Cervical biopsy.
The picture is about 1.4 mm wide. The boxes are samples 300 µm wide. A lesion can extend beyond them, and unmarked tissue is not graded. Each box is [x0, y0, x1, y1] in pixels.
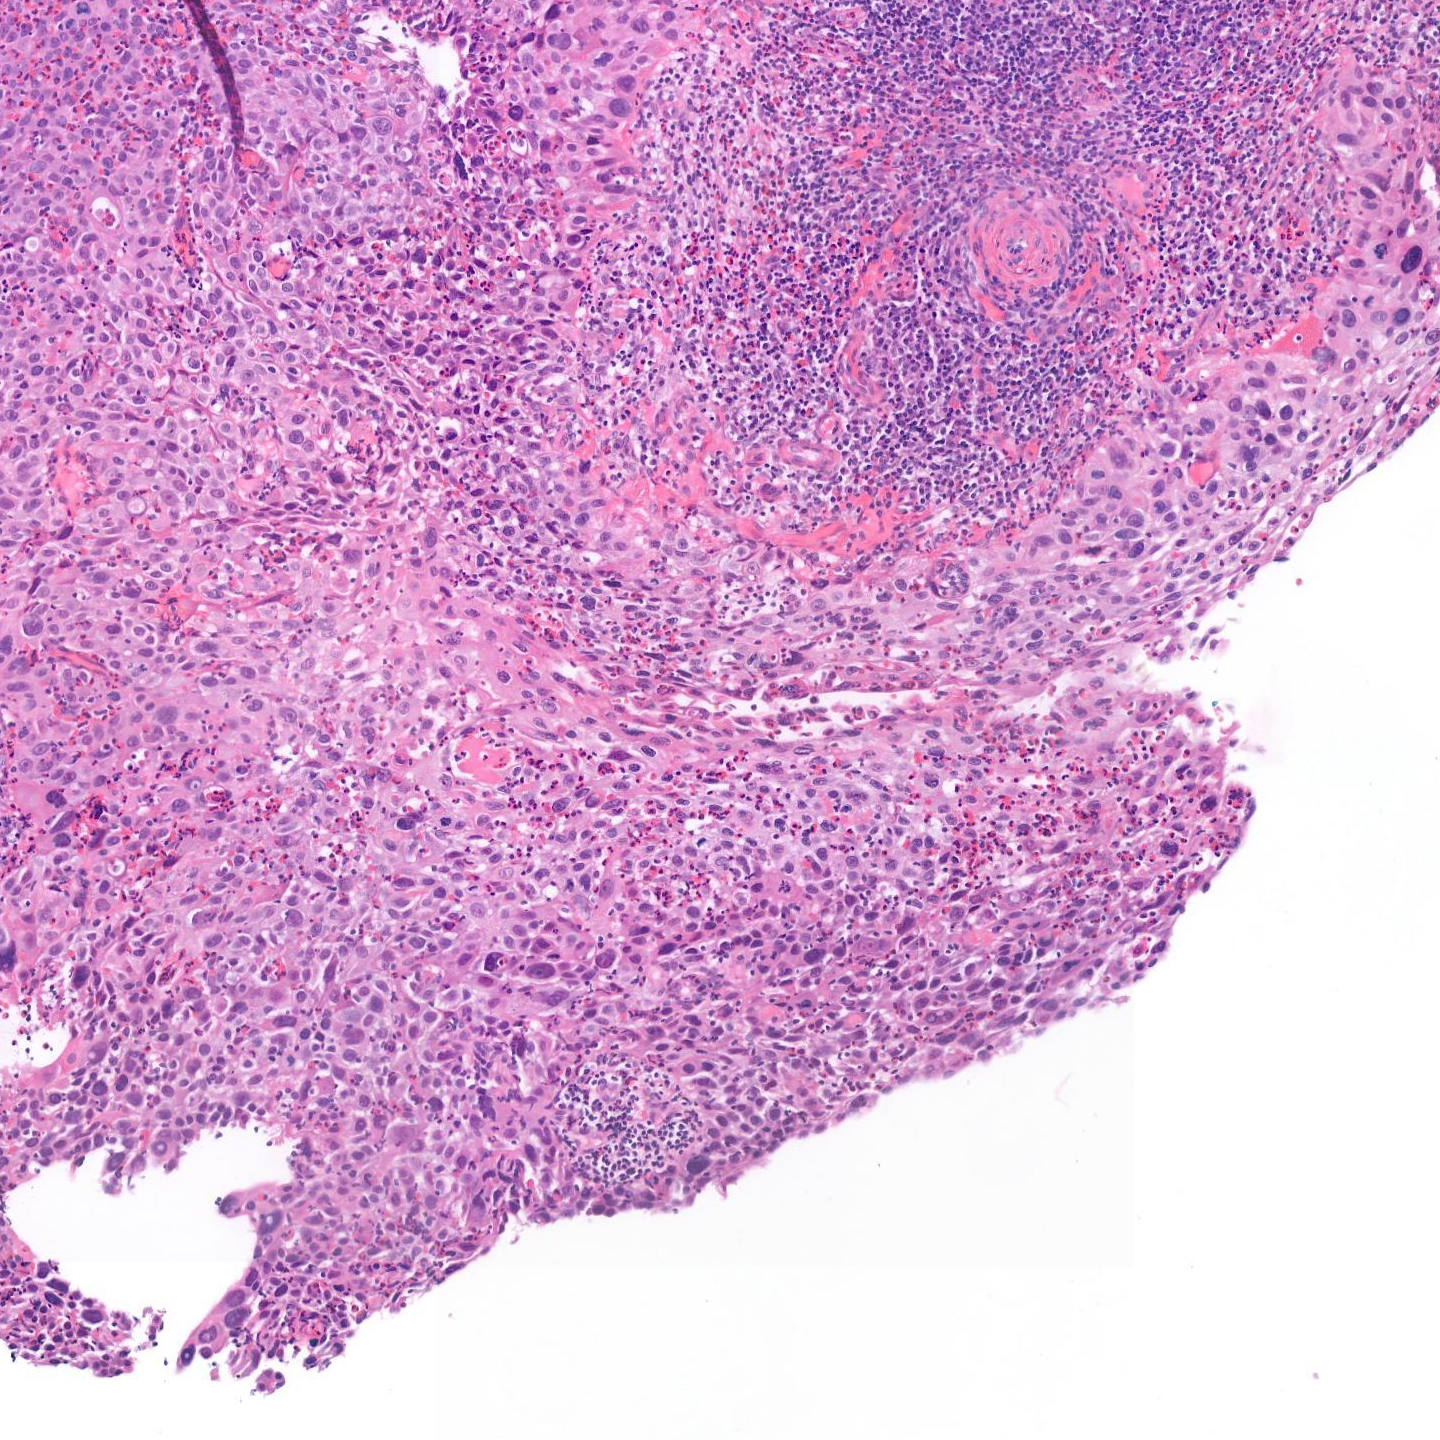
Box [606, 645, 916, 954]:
Invasive squamous carcinoma.
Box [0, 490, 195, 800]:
Invasive squamous carcinoma.